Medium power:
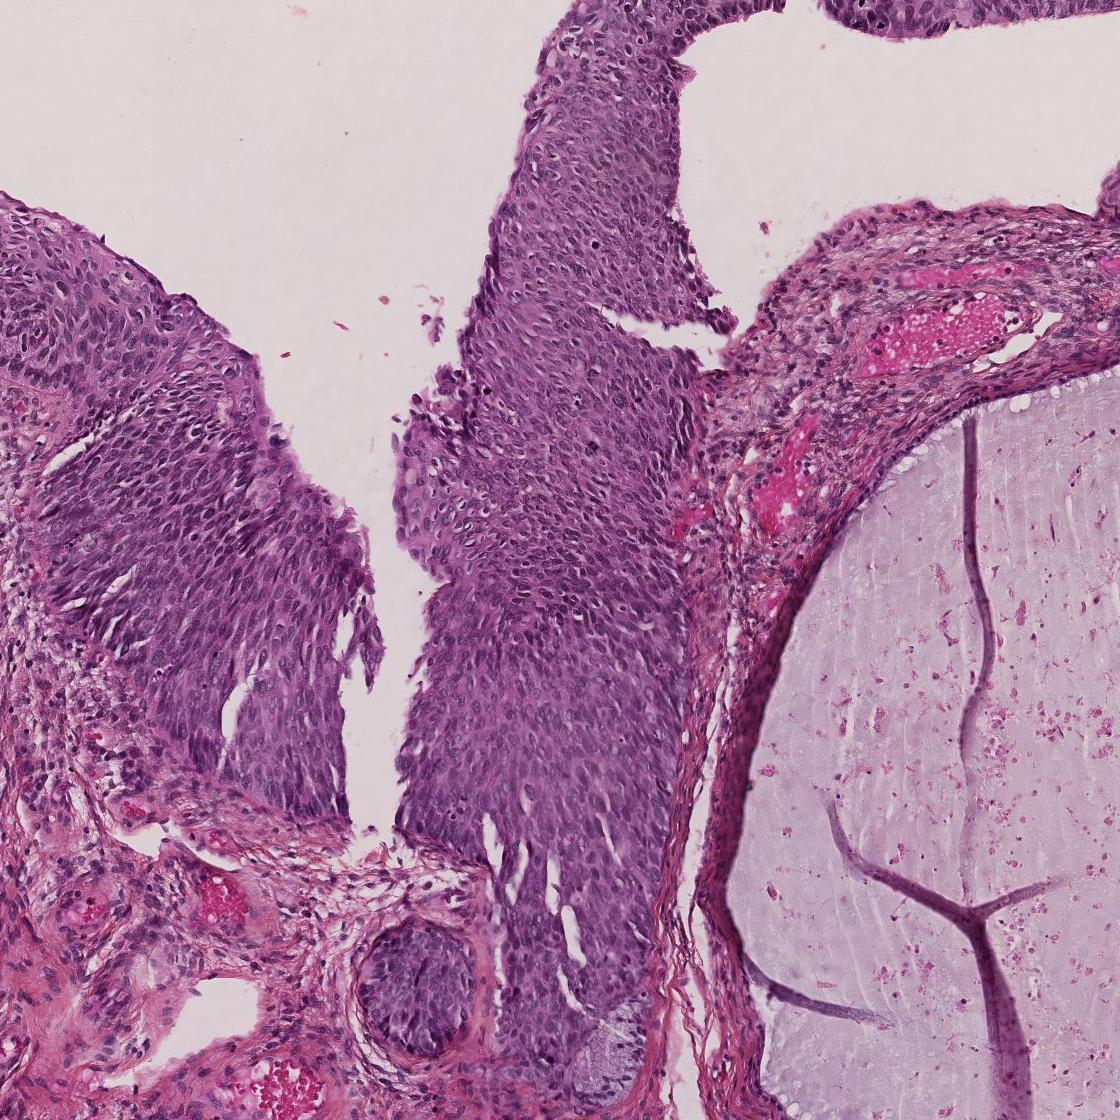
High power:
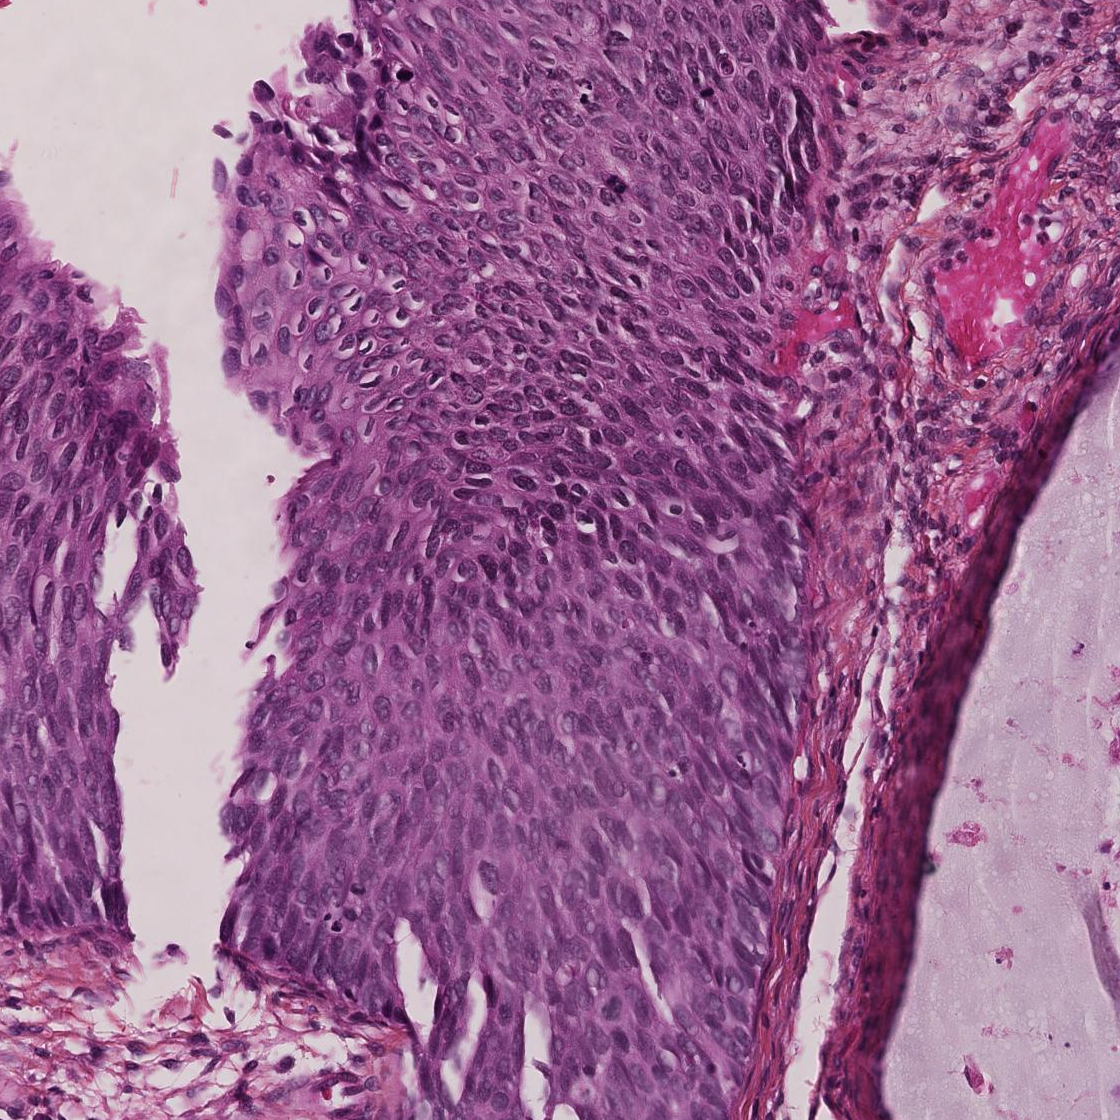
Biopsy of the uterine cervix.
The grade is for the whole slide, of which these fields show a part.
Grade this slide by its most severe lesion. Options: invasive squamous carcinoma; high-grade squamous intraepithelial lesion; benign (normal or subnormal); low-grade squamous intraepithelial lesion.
High-grade squamous intraepithelial lesion.